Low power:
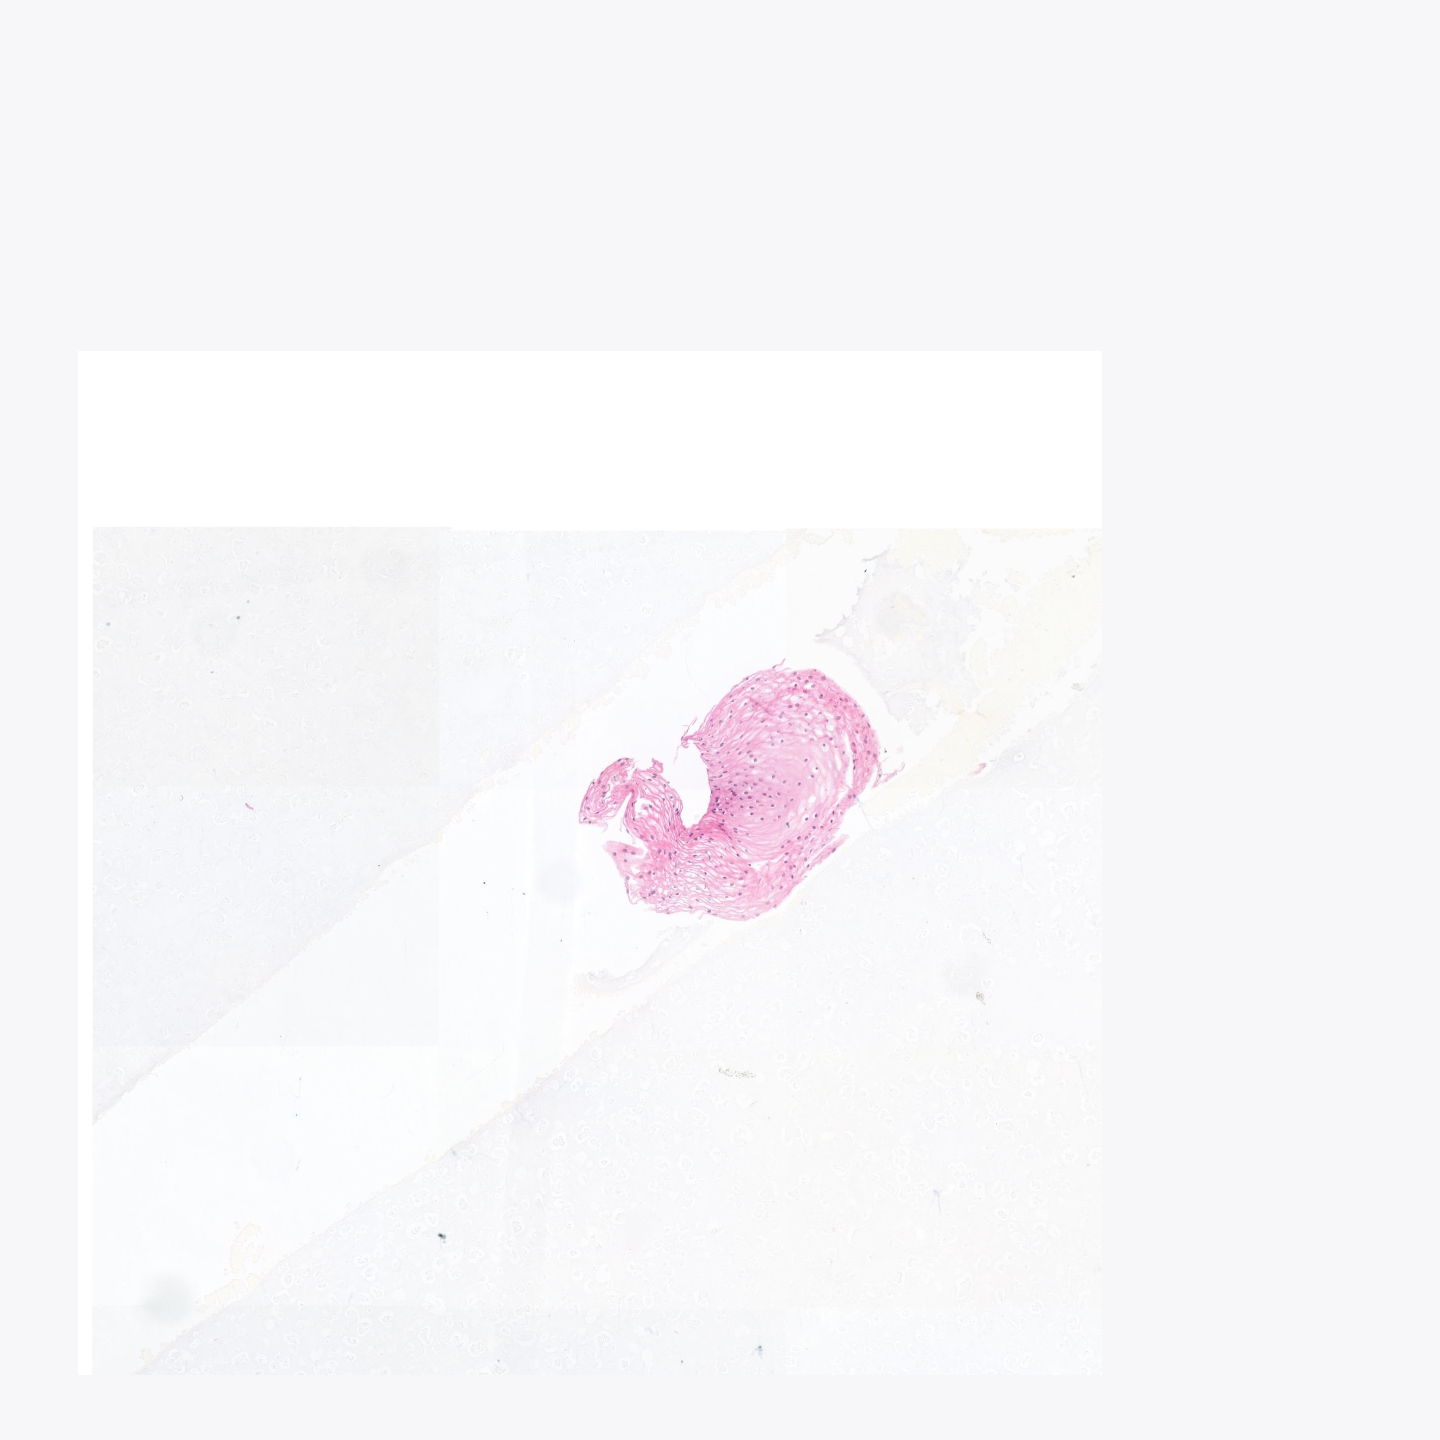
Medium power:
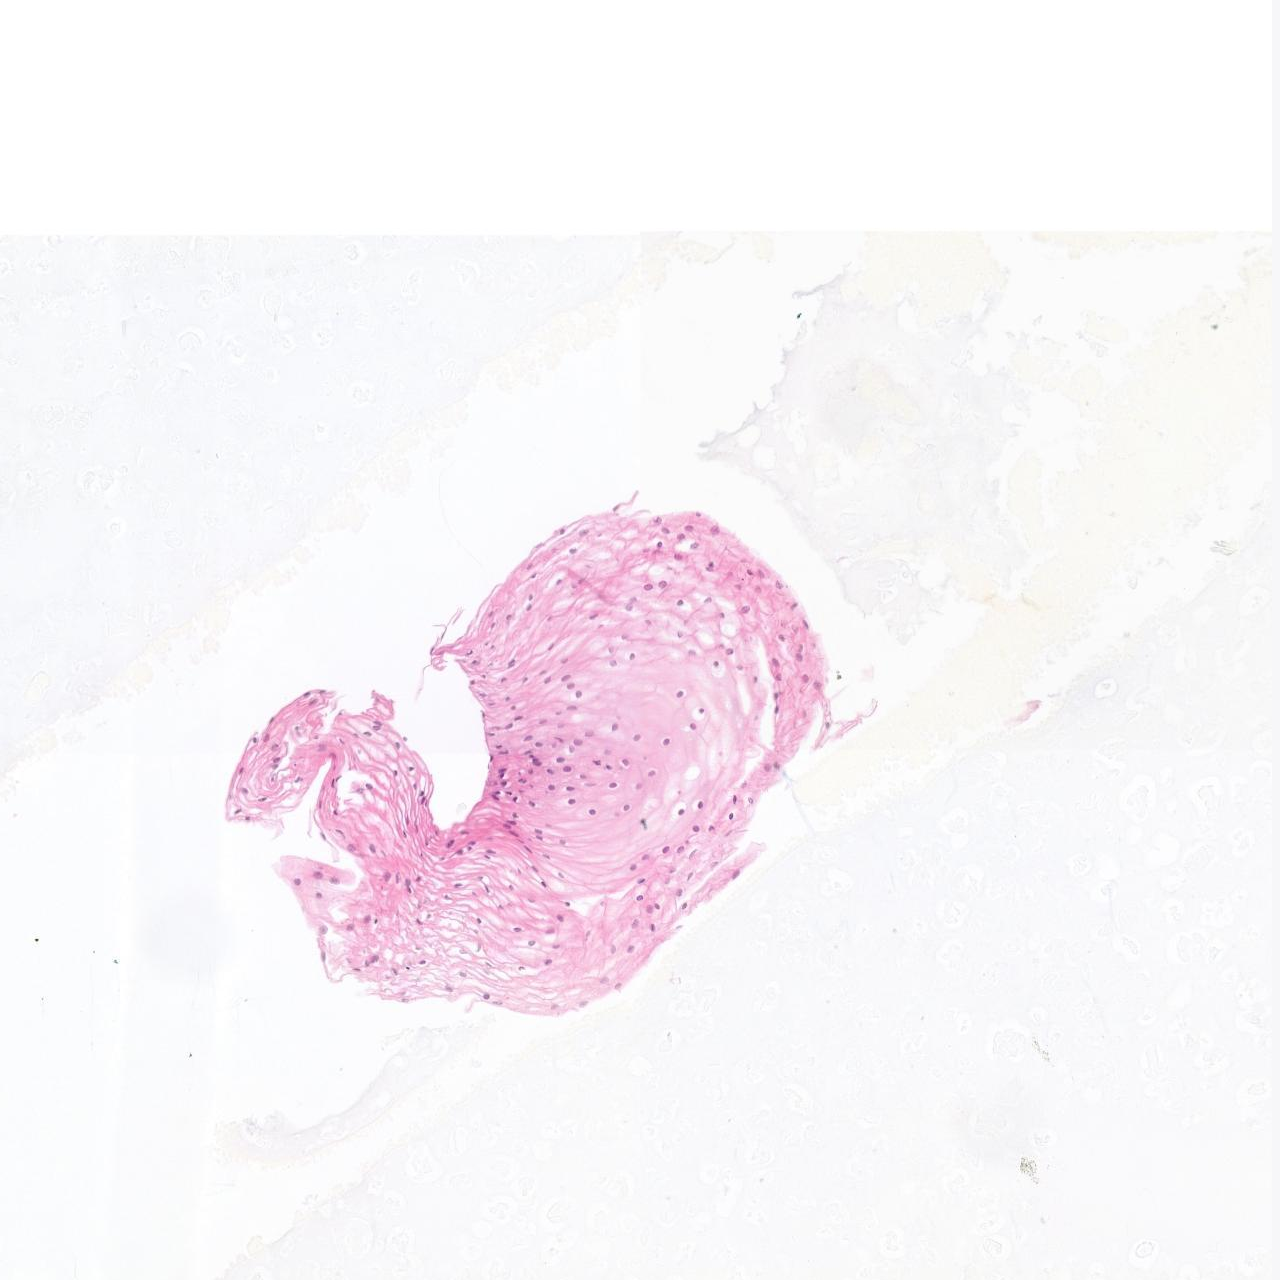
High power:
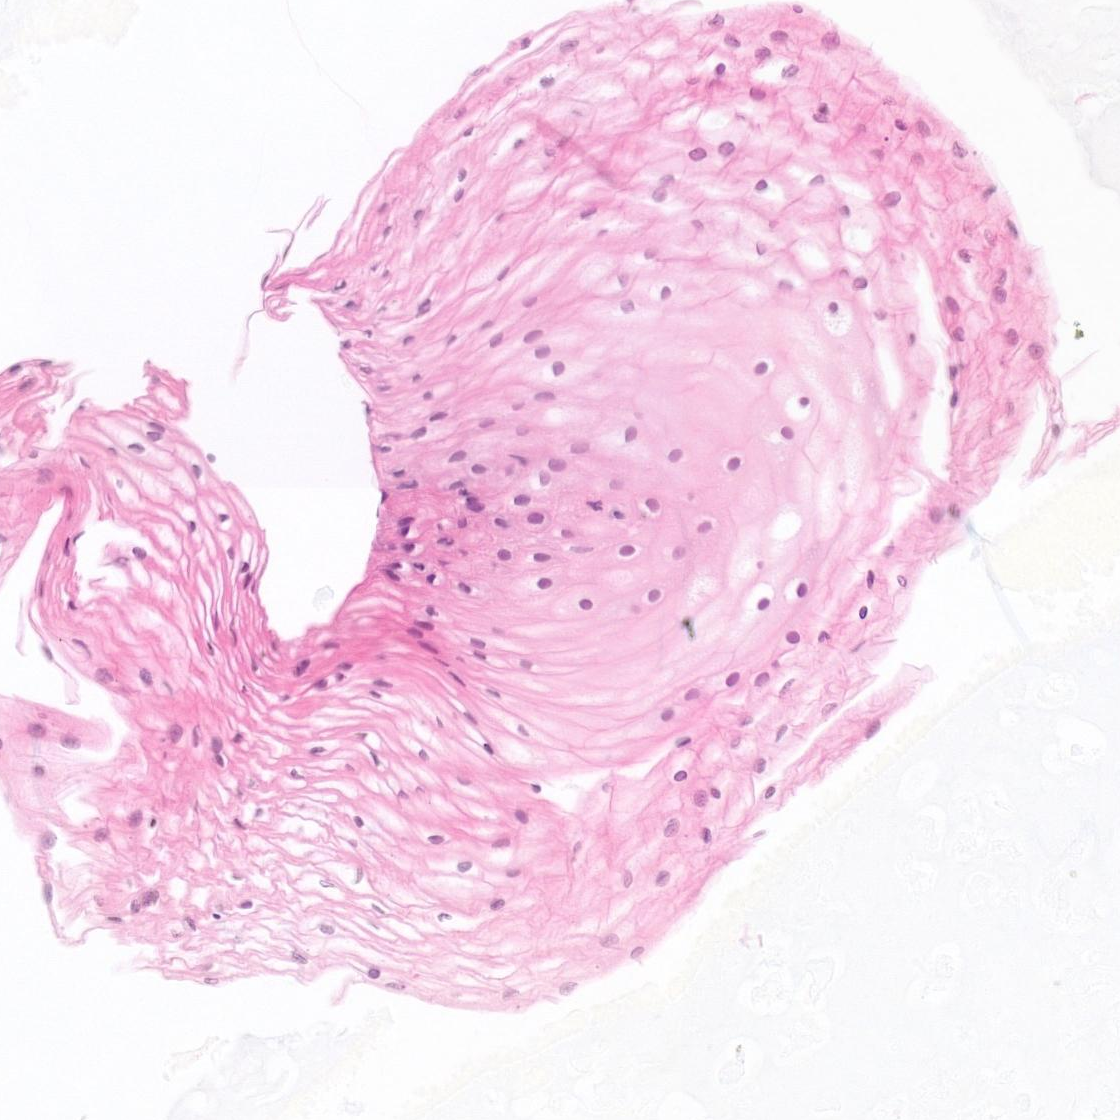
Biopsy of the uterine cervix.
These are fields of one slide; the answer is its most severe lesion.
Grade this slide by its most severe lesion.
Benign (normal or subnormal).